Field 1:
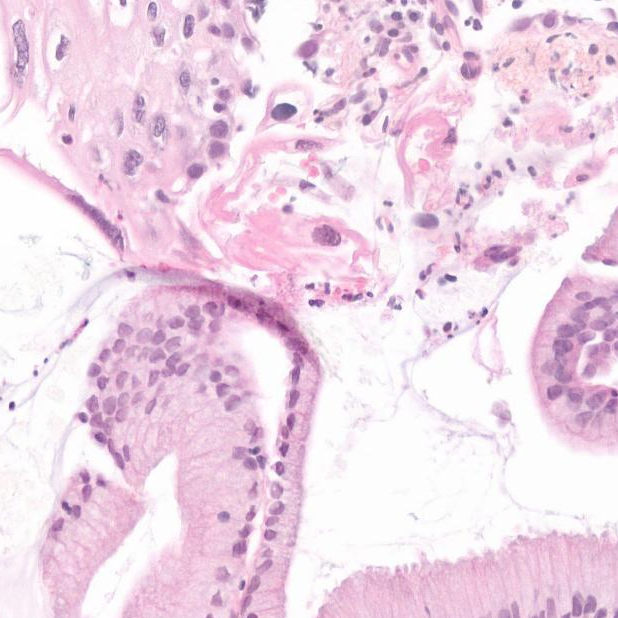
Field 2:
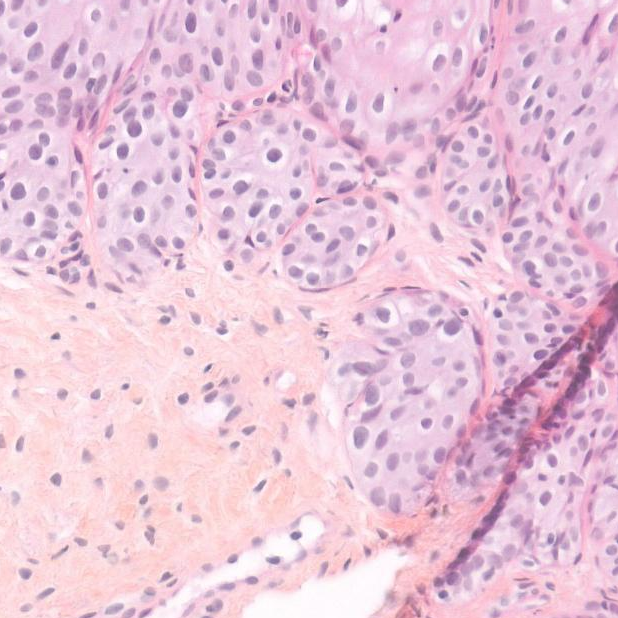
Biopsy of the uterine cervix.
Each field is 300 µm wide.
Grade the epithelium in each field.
Field 1: LSIL (low-grade squamous intraepithelial lesion).
Field 2: benign.